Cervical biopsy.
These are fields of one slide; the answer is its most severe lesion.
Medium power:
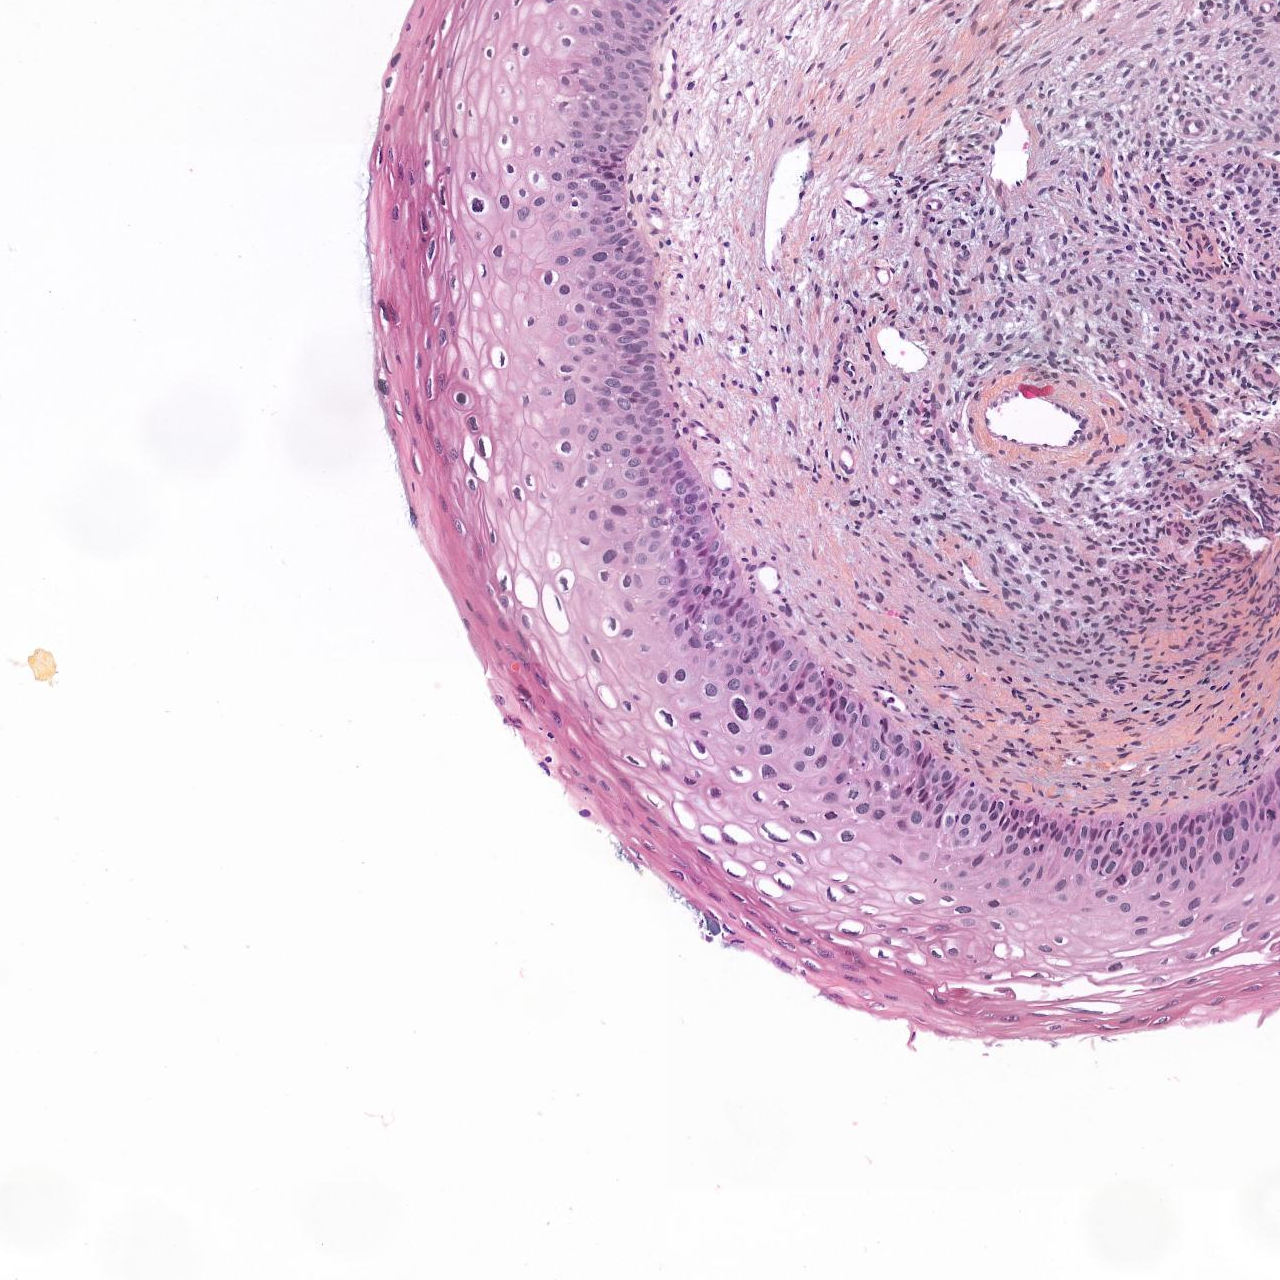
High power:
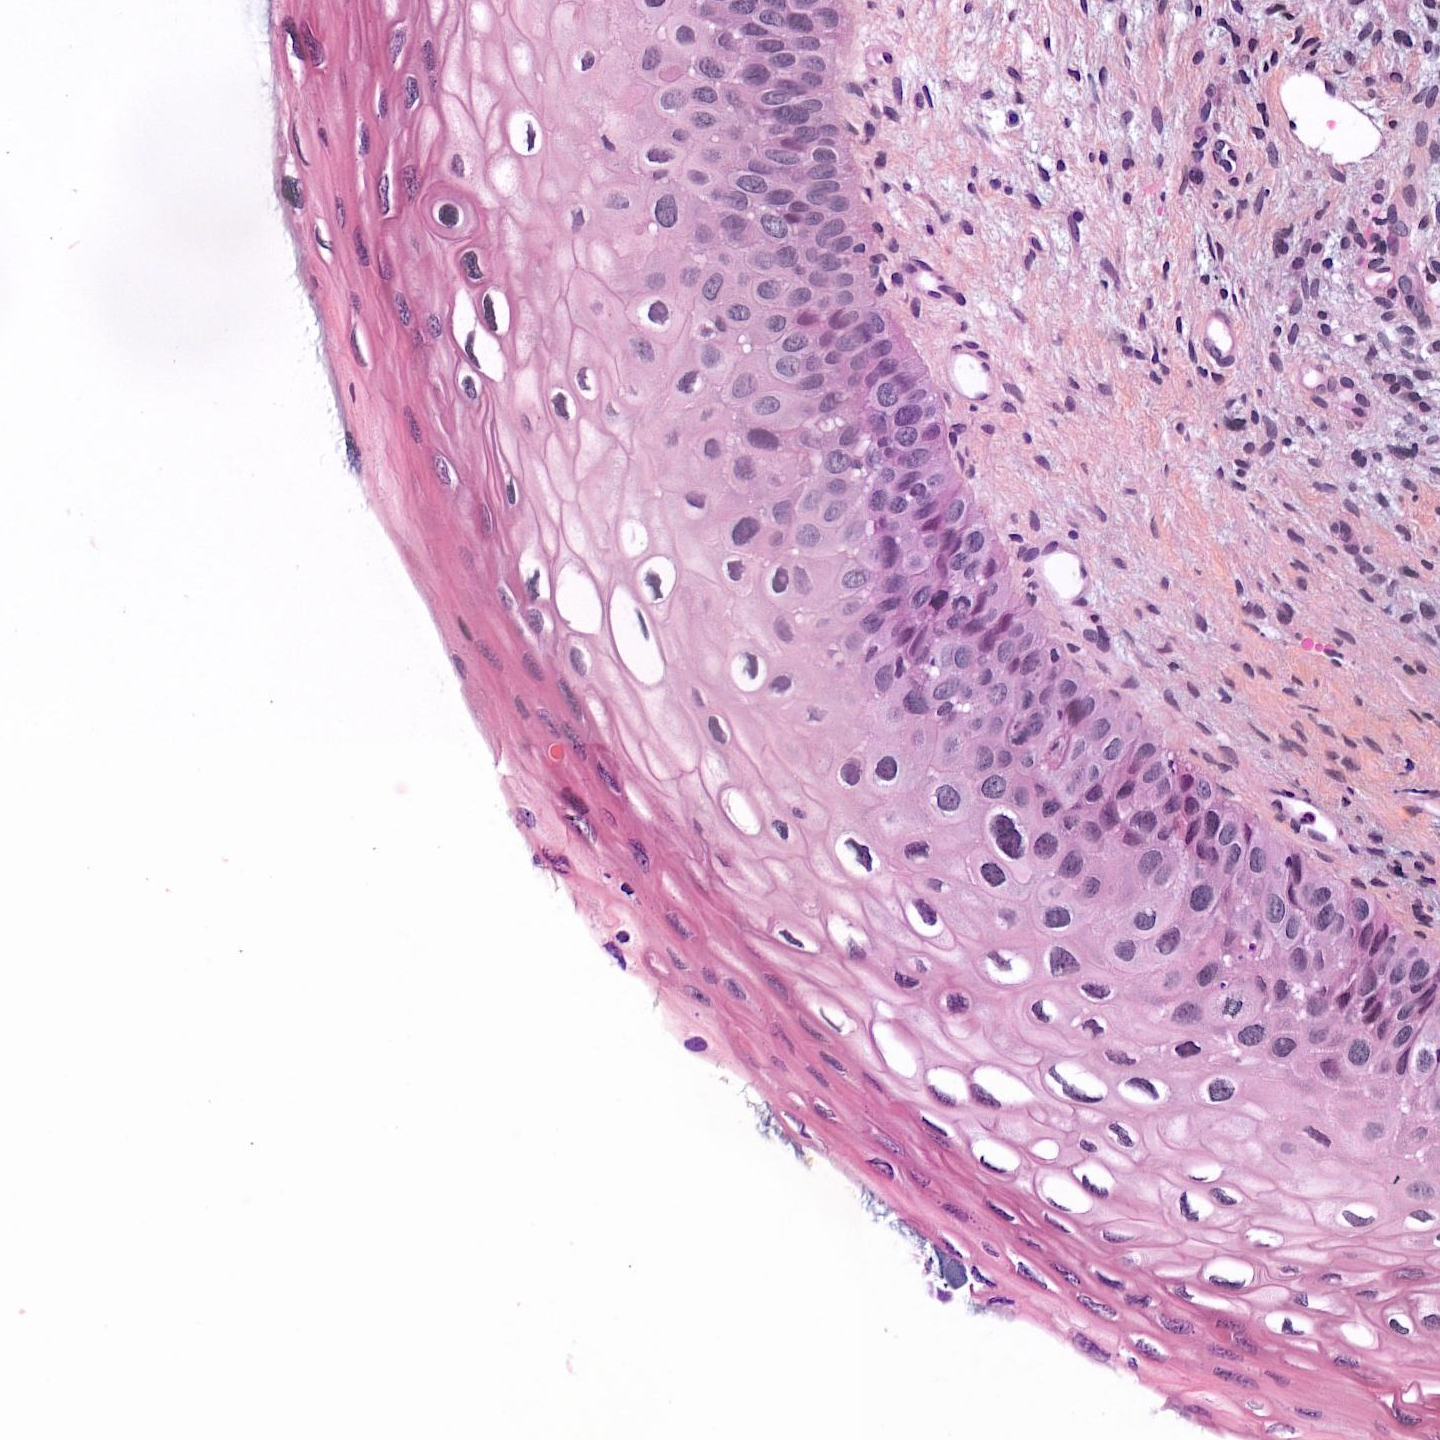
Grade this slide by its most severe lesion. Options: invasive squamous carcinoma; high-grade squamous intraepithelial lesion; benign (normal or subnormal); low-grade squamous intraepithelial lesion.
Low-grade squamous intraepithelial lesion.